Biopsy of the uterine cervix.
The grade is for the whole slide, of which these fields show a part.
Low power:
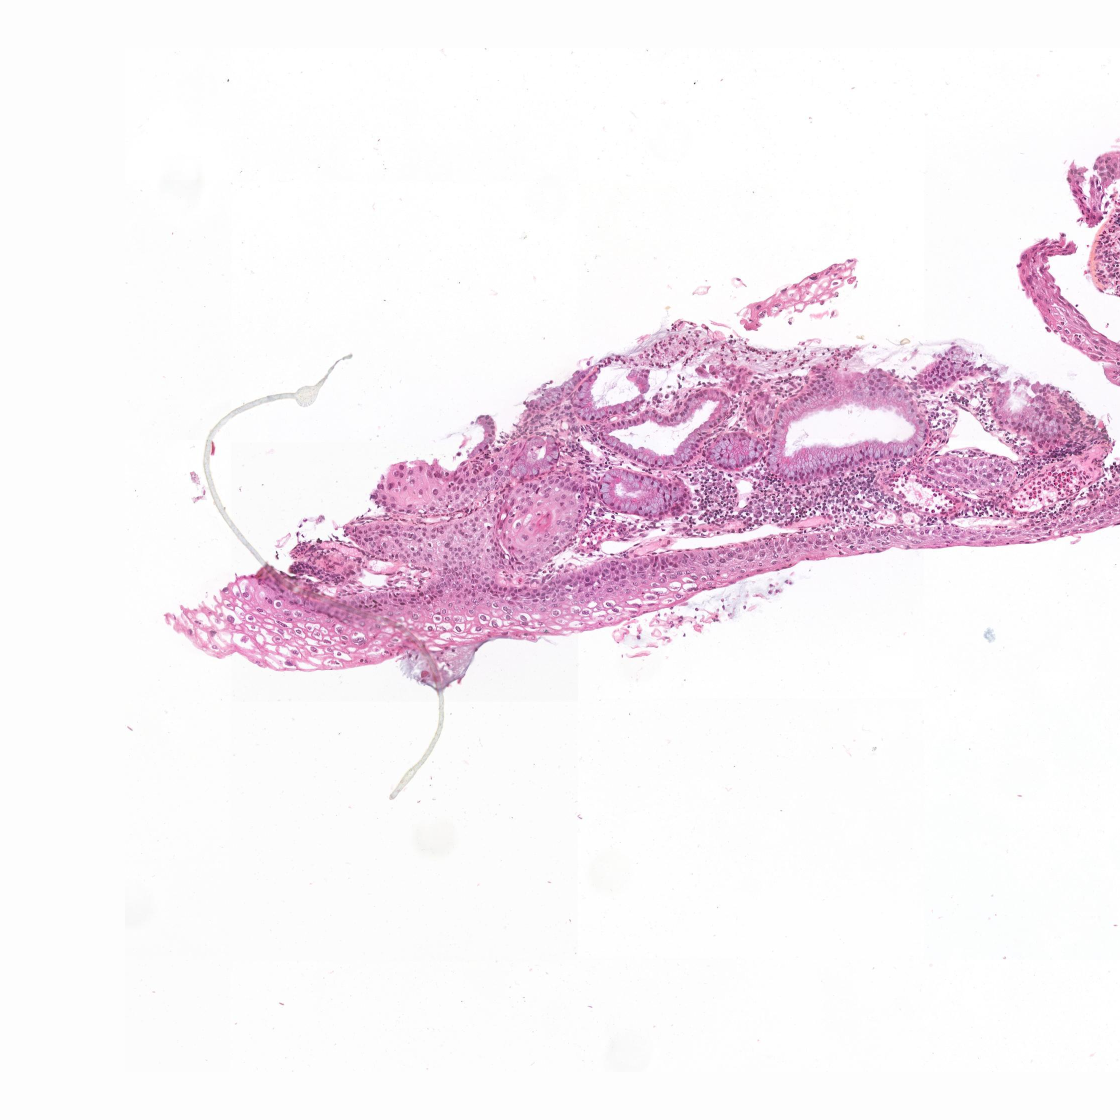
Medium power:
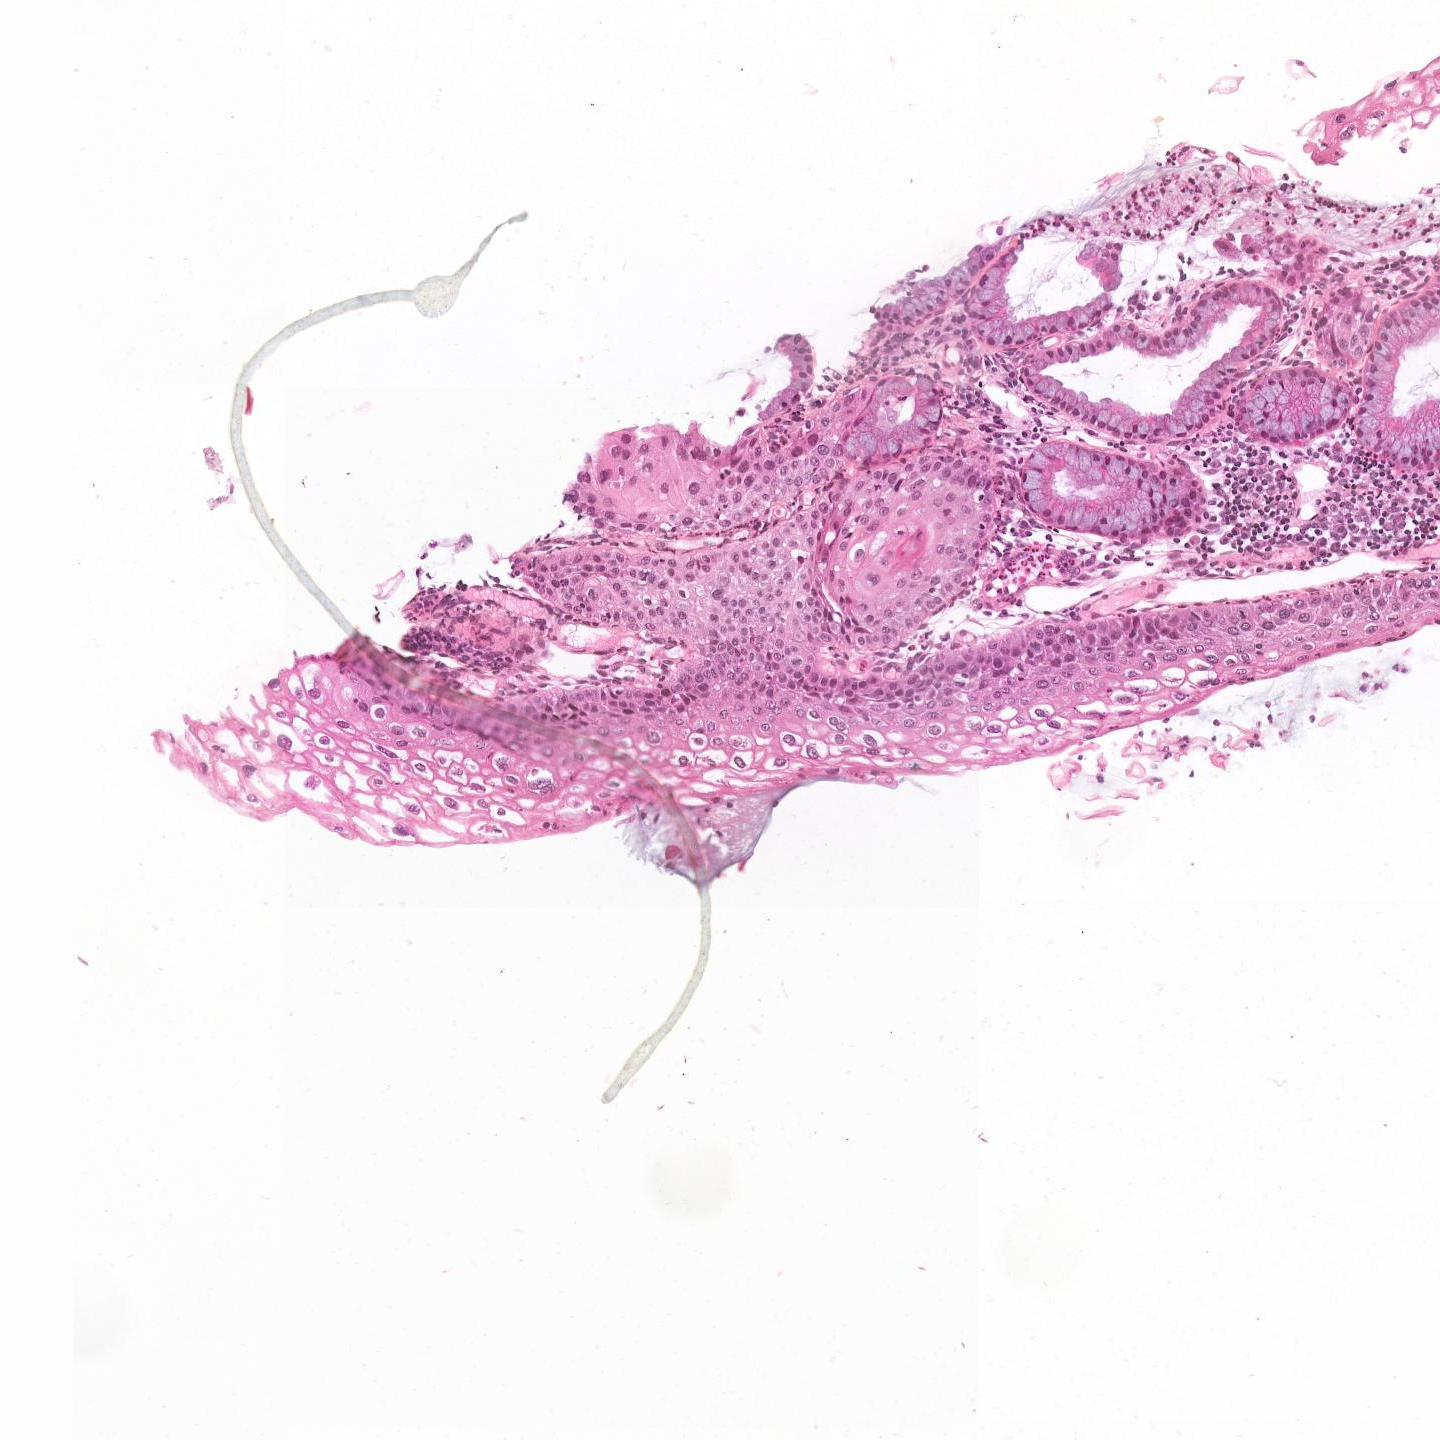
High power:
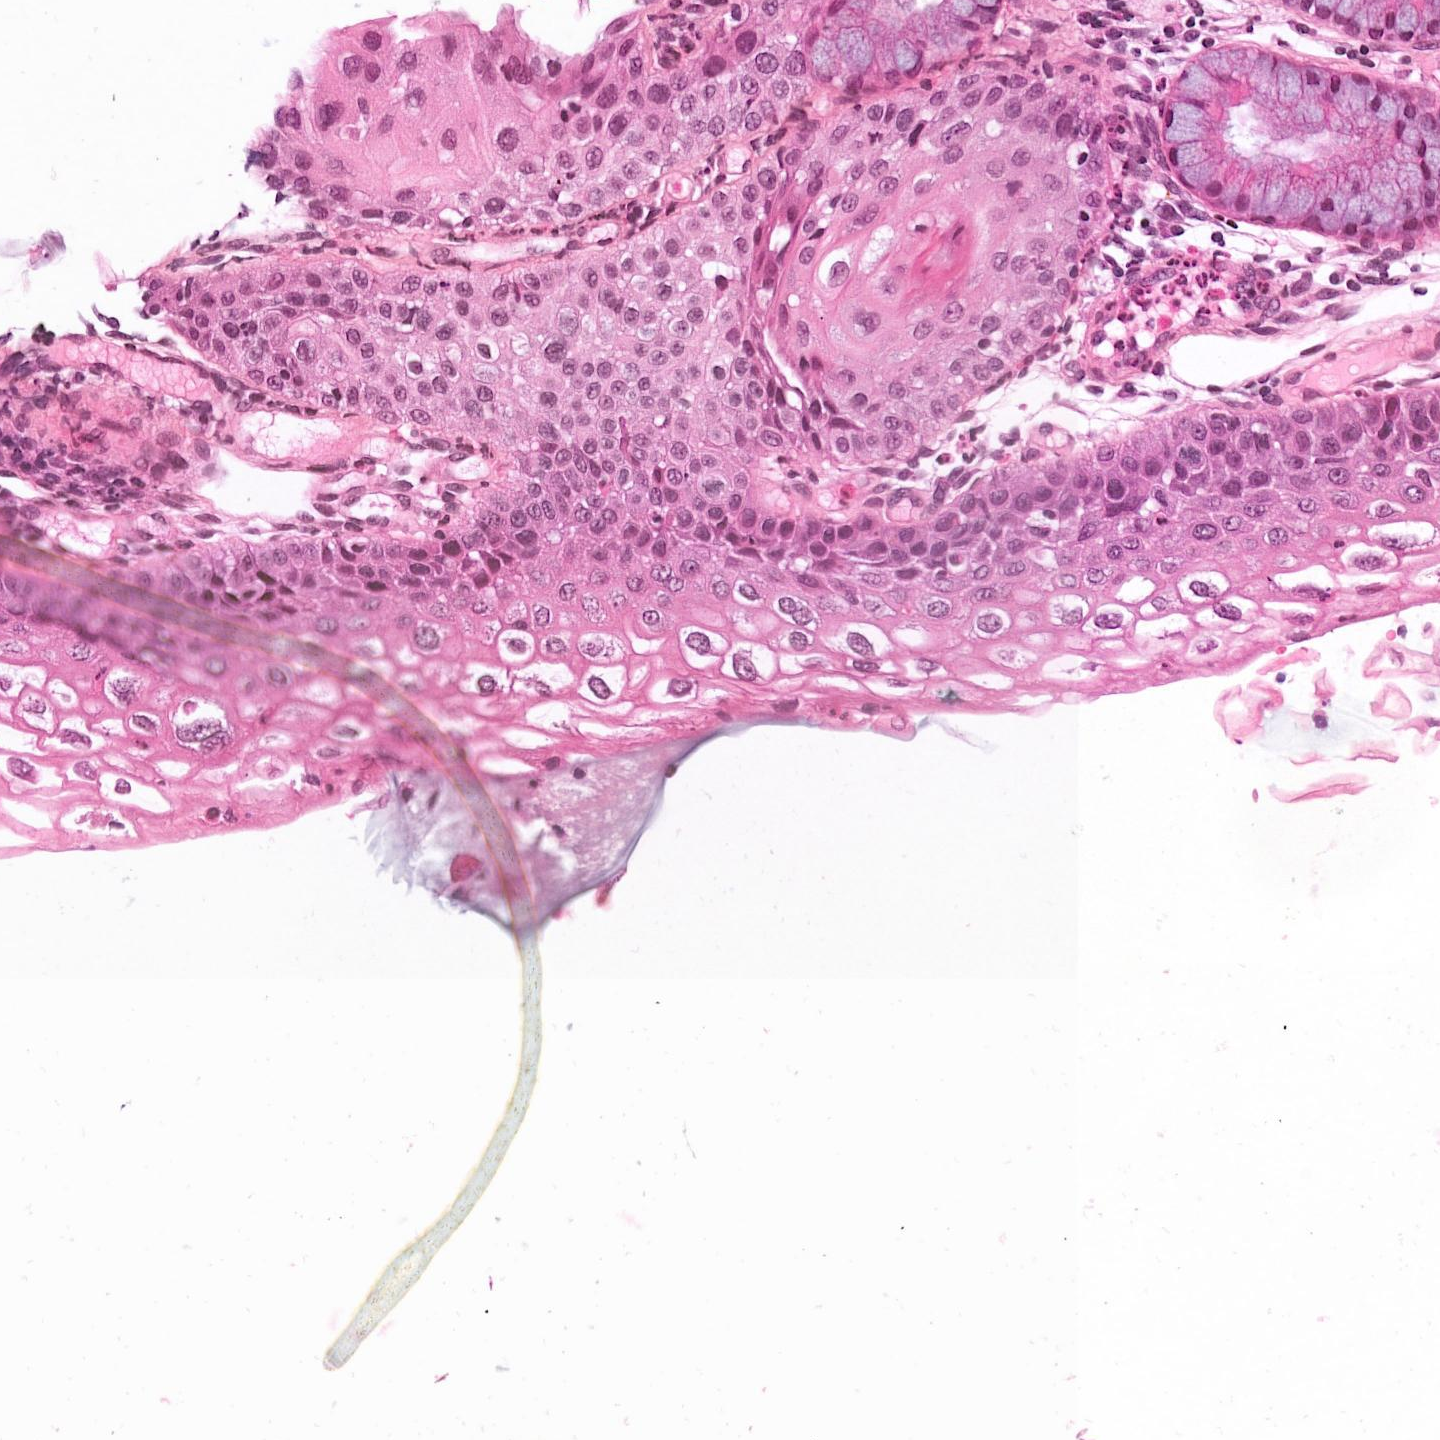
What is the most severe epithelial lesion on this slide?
LSIL (low-grade squamous intraepithelial lesion).